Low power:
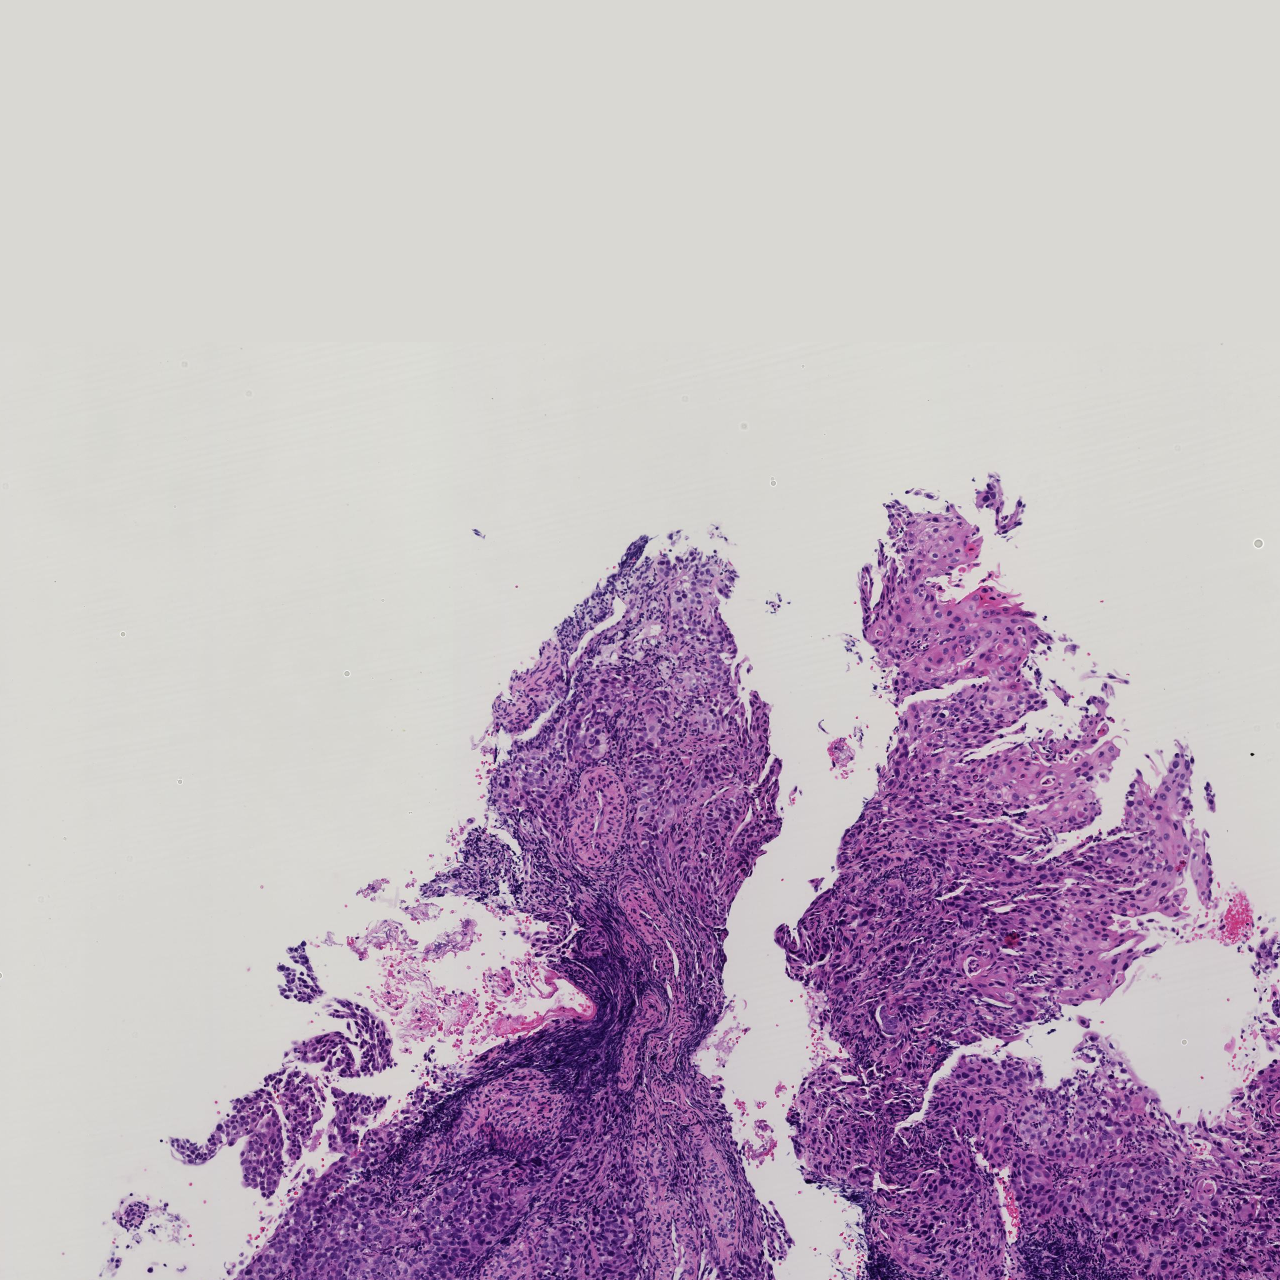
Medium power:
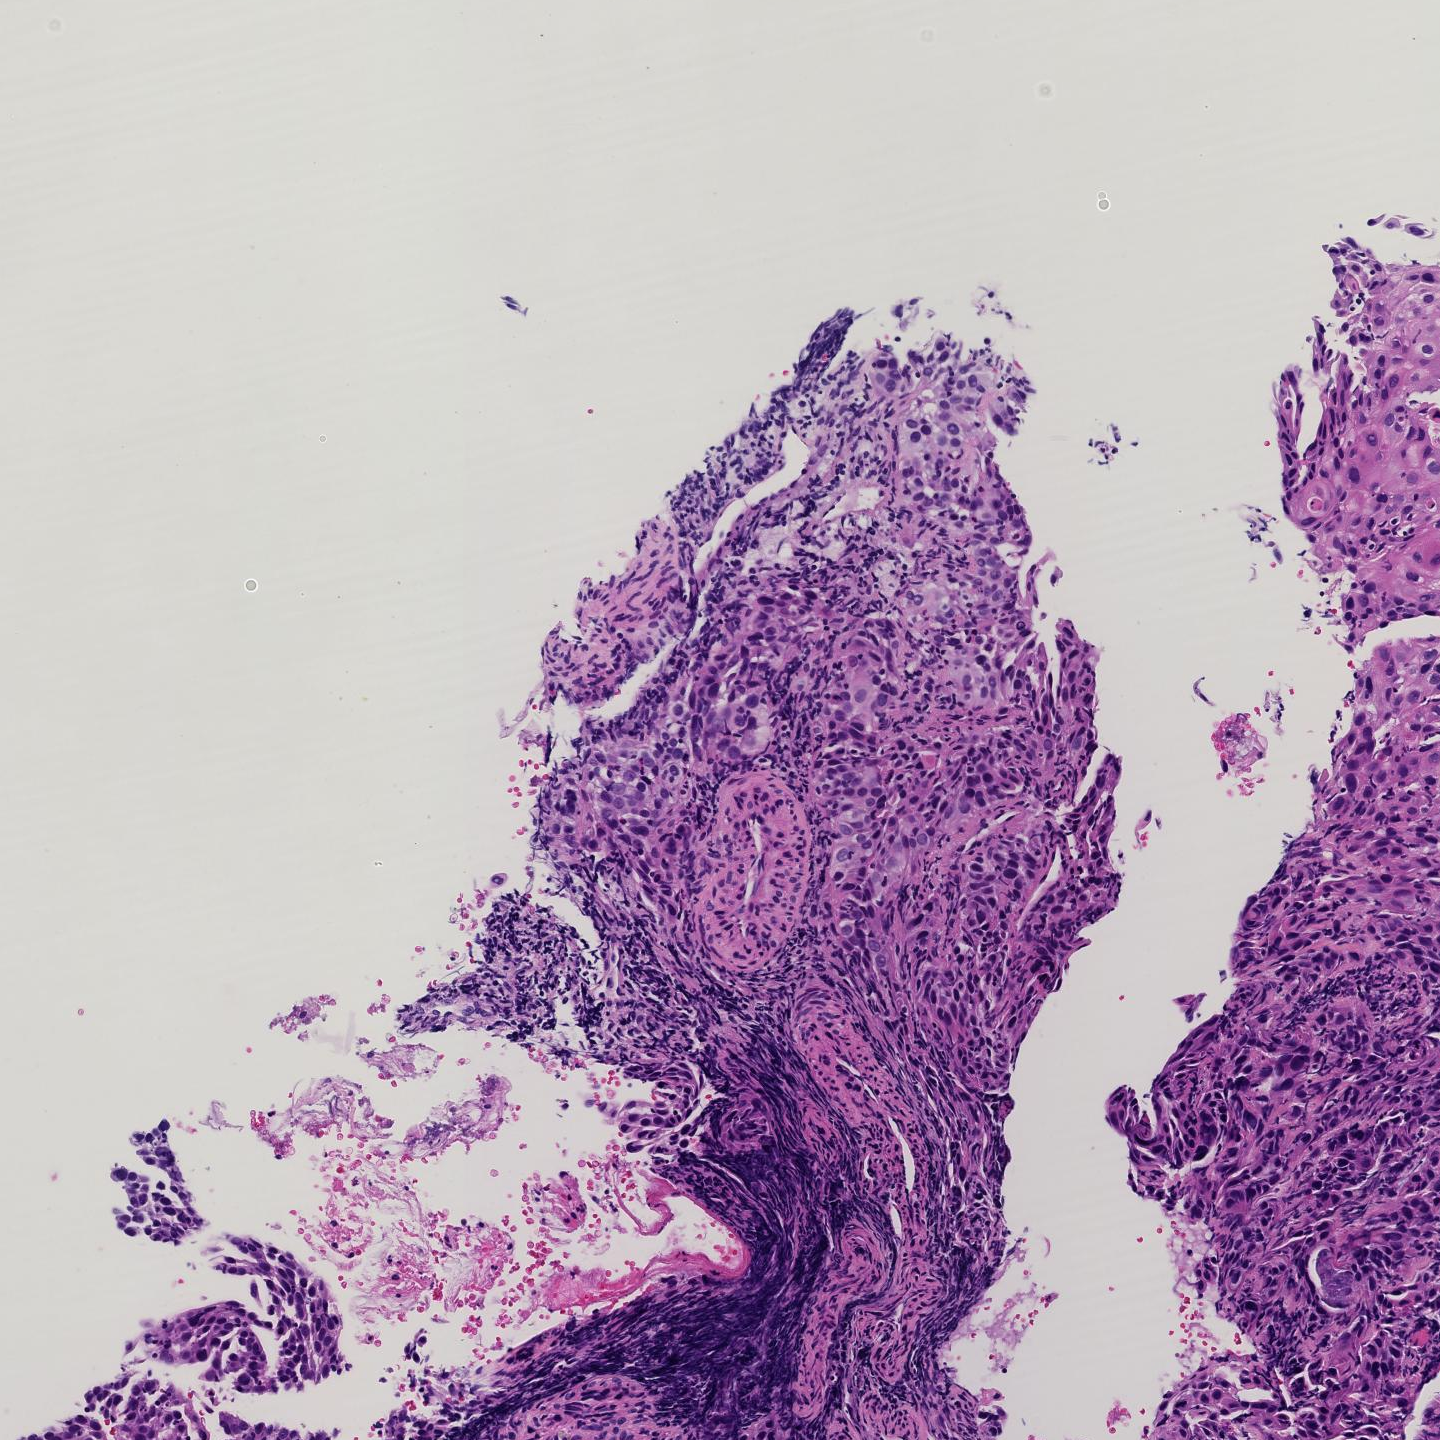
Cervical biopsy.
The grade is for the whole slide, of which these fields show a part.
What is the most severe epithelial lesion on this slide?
Slide grade: invasive cancer (squamous carcinoma).